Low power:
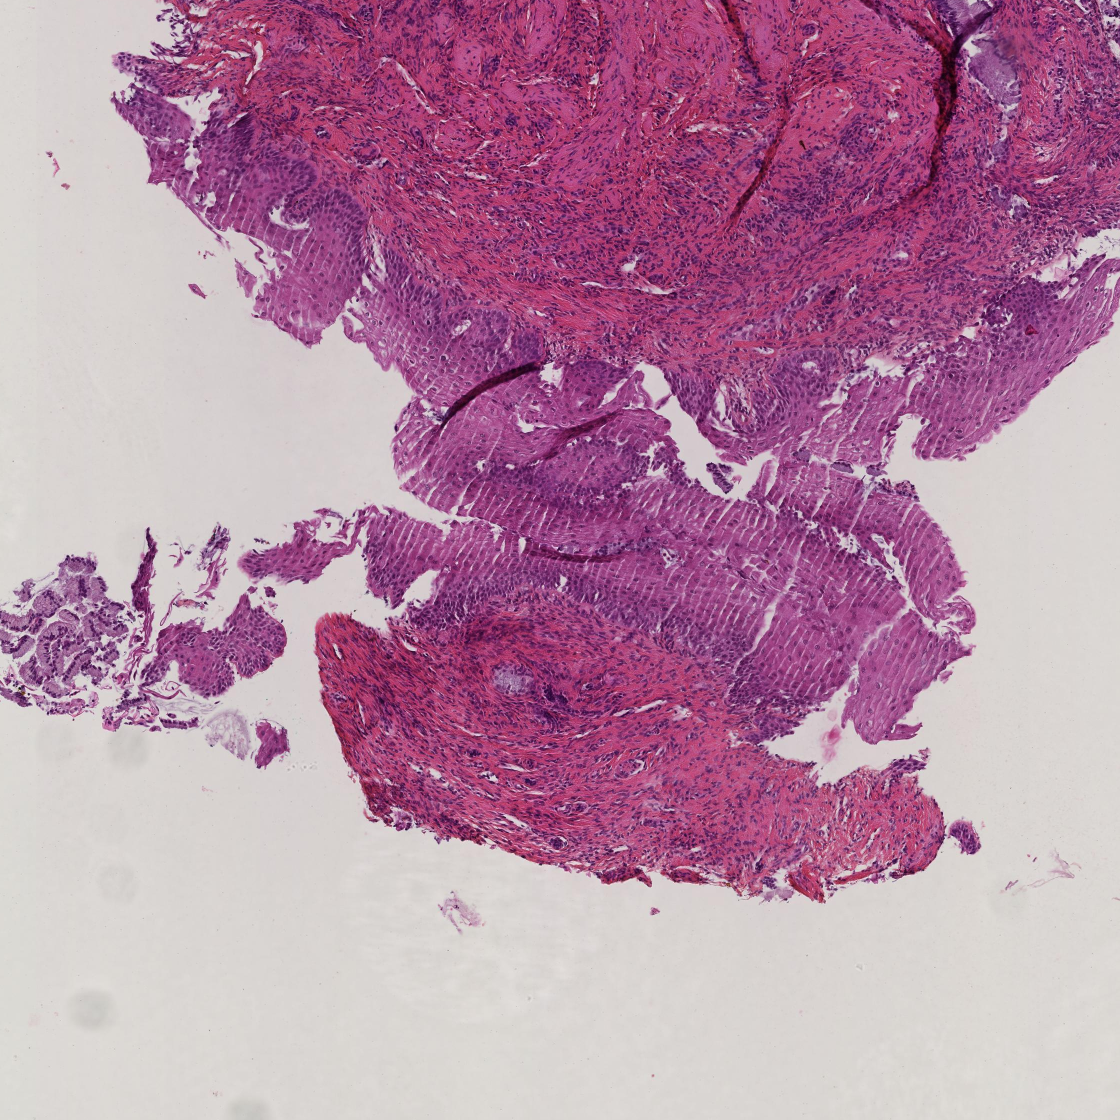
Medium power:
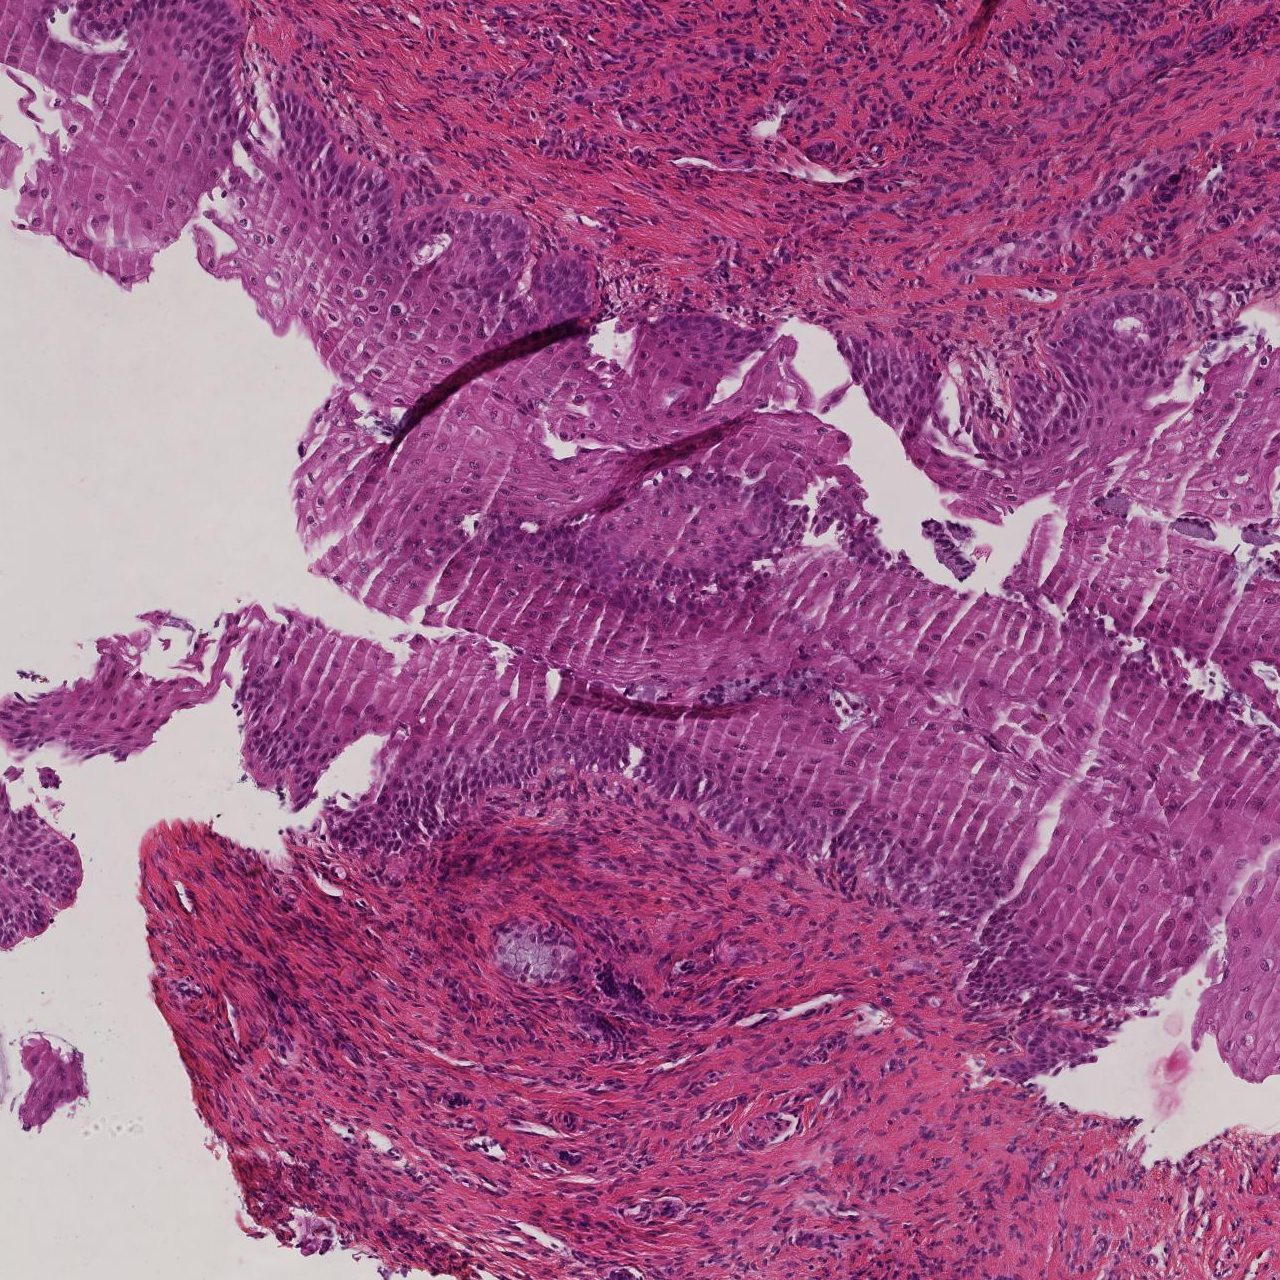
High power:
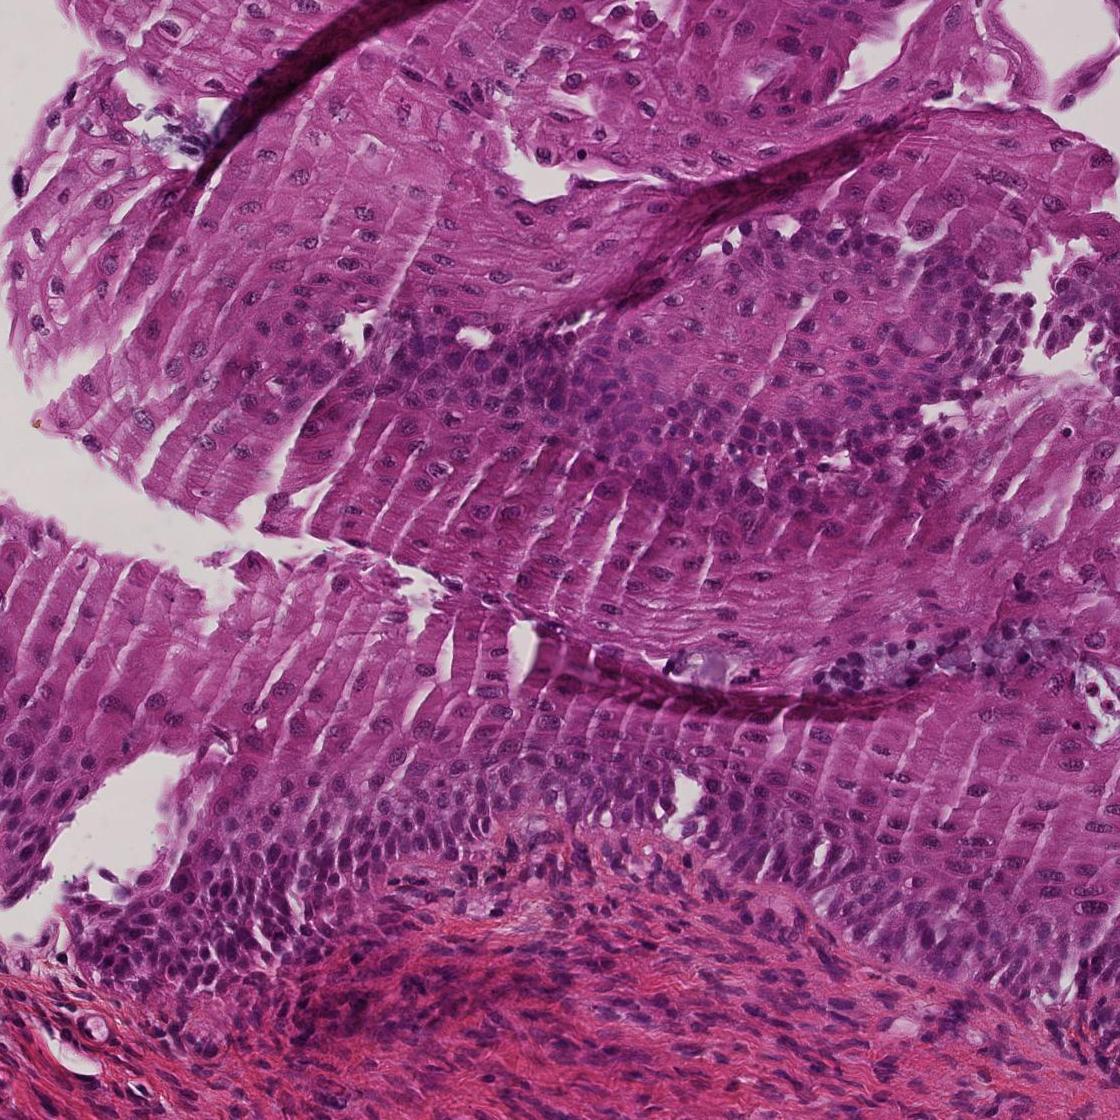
Cervical biopsy.
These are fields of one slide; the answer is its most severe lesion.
Benign (normal or subnormal).